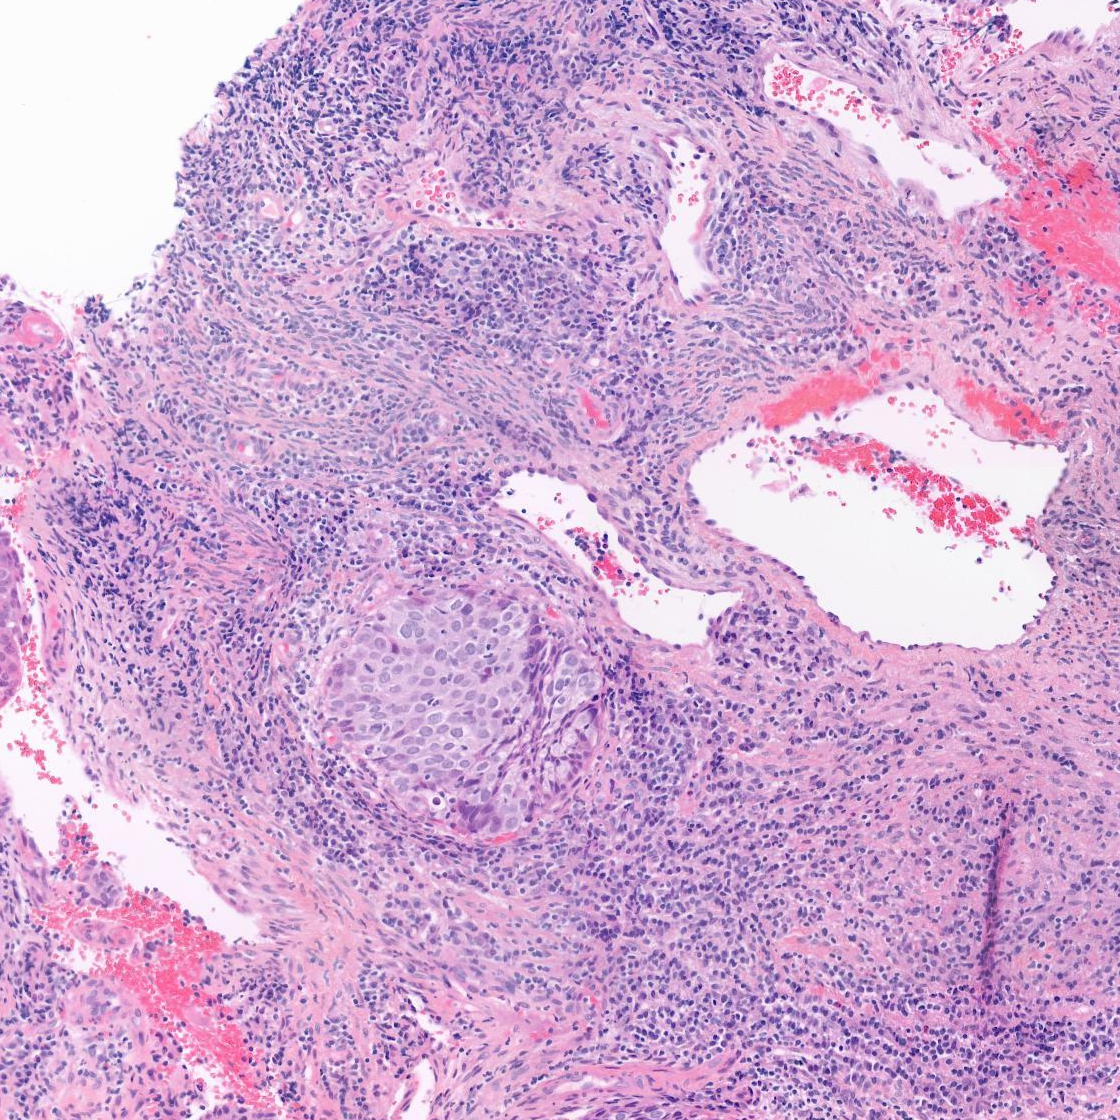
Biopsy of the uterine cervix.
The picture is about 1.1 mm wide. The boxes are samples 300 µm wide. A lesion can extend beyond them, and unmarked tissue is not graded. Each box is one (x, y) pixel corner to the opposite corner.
Invasive cancer (squamous carcinoma): (433, 495) to (742, 804)